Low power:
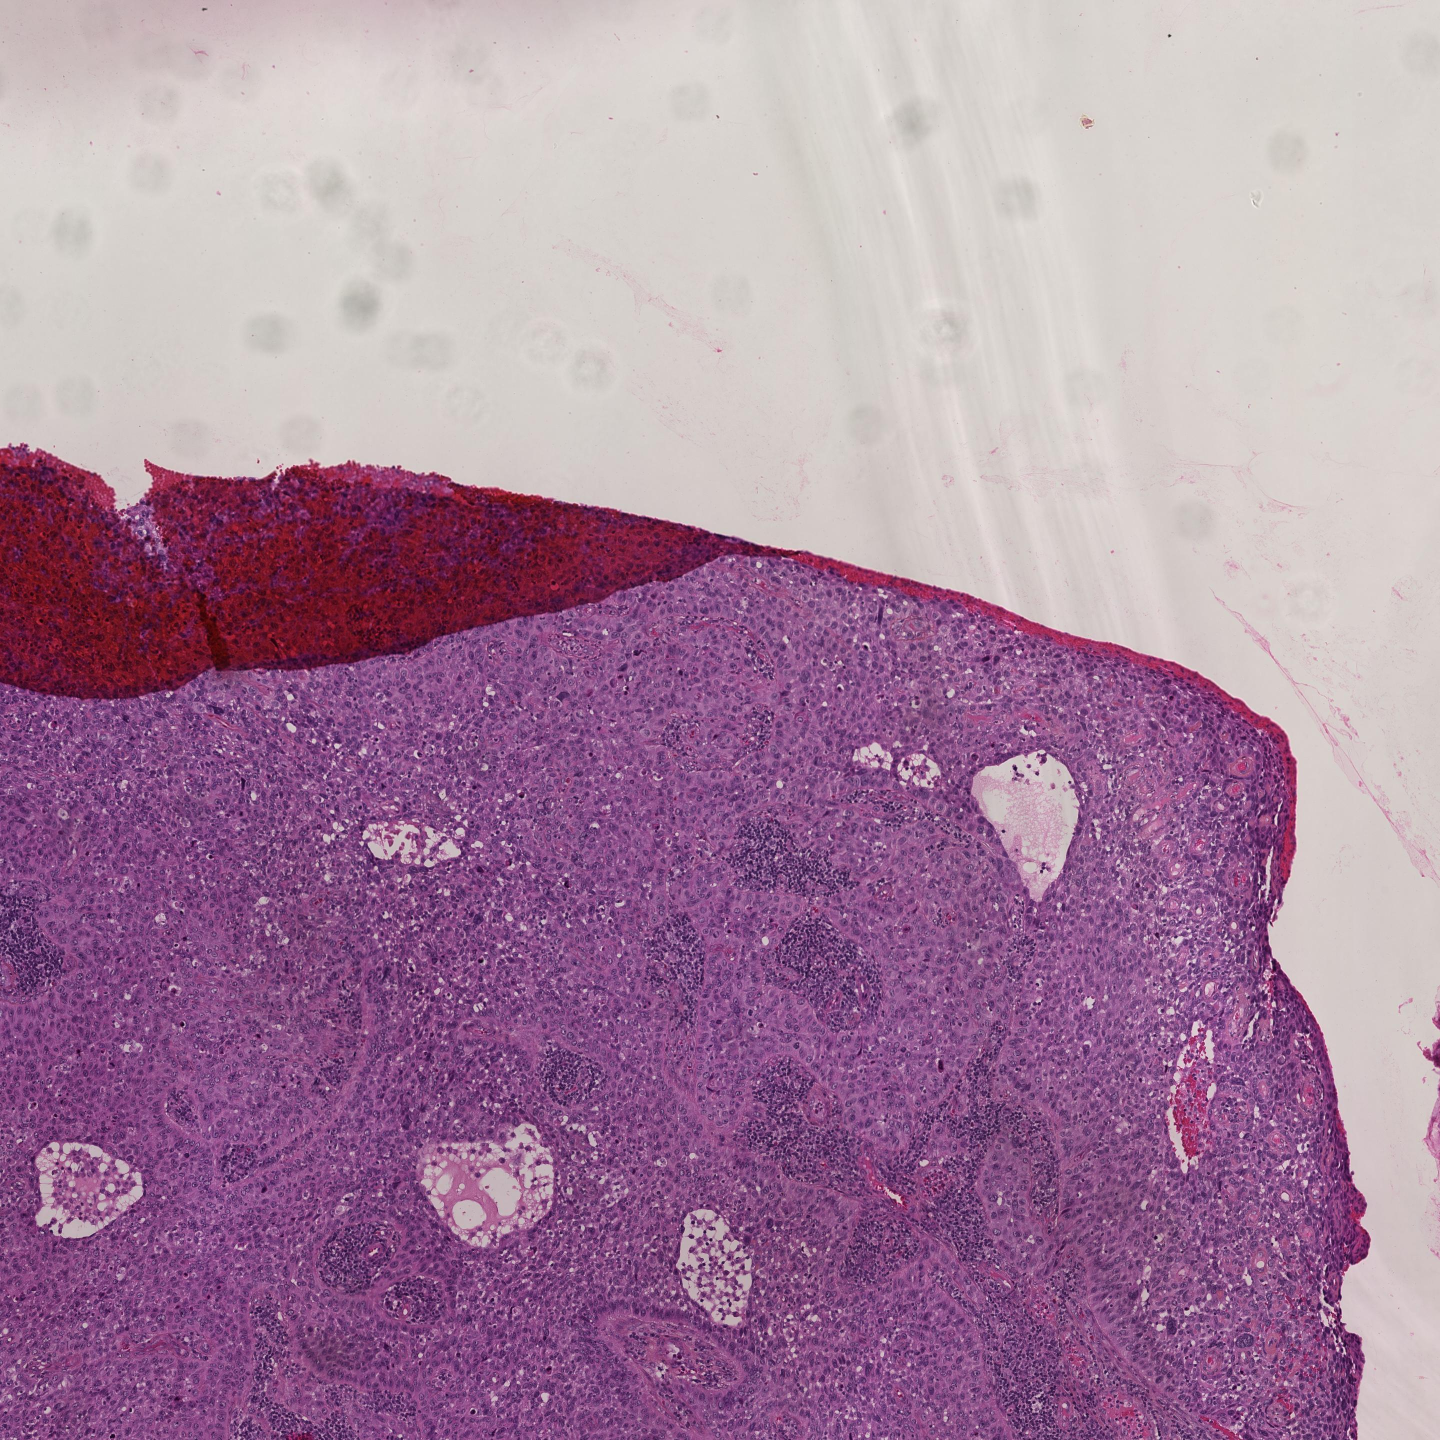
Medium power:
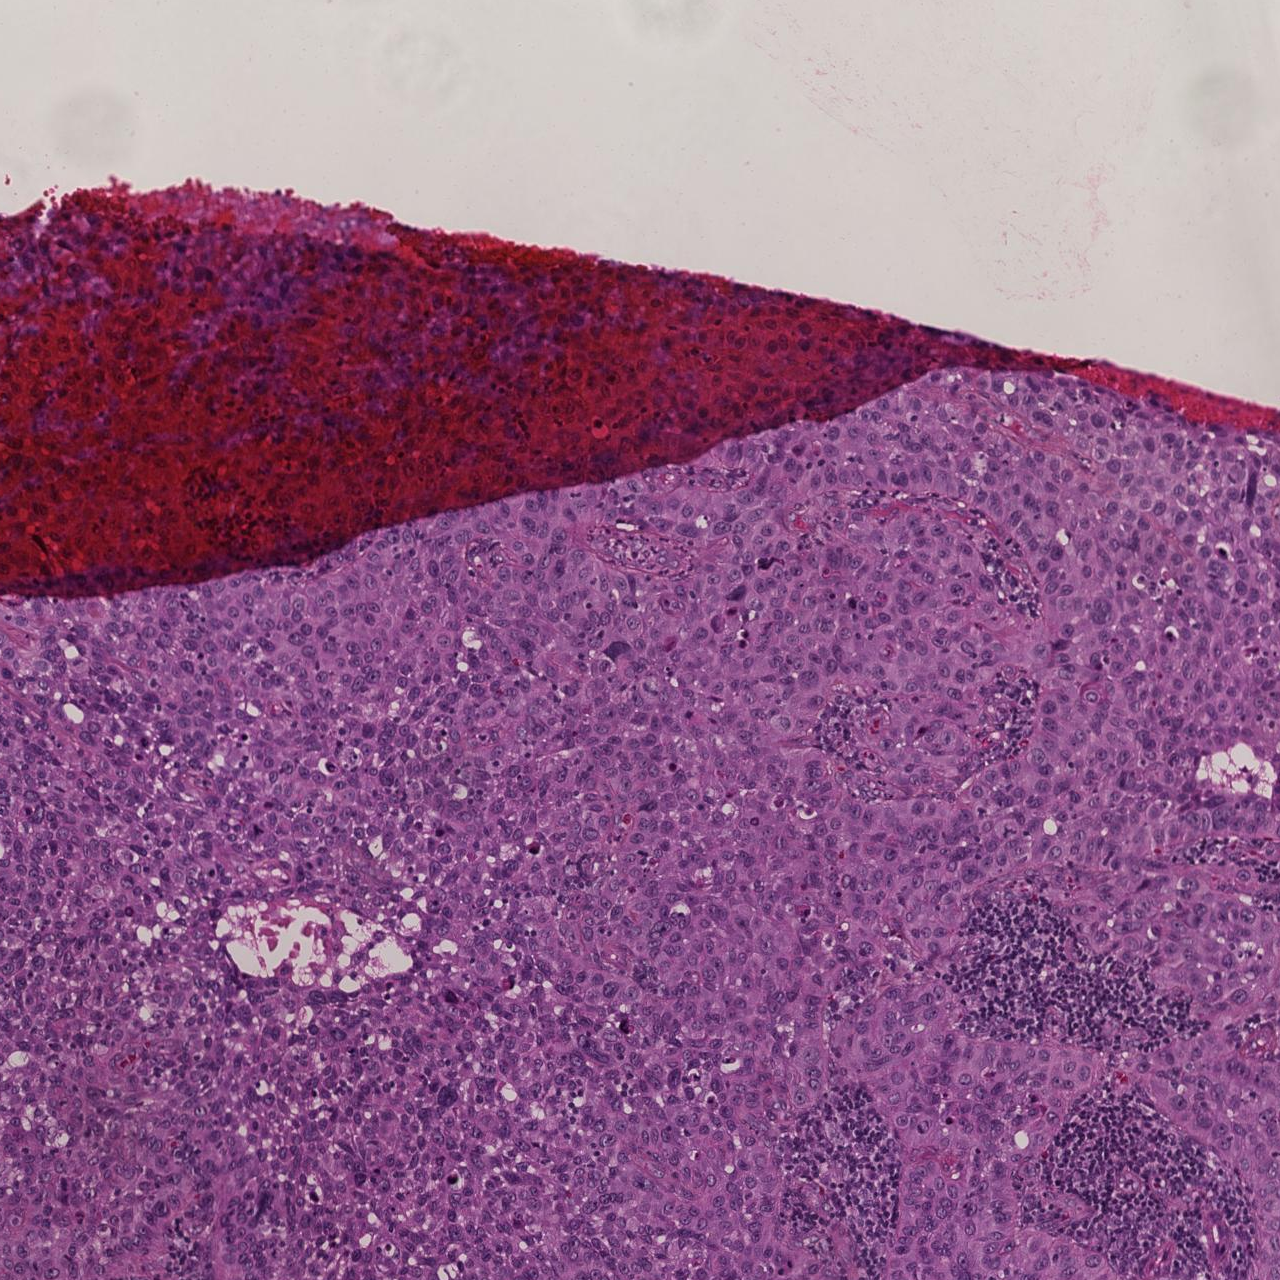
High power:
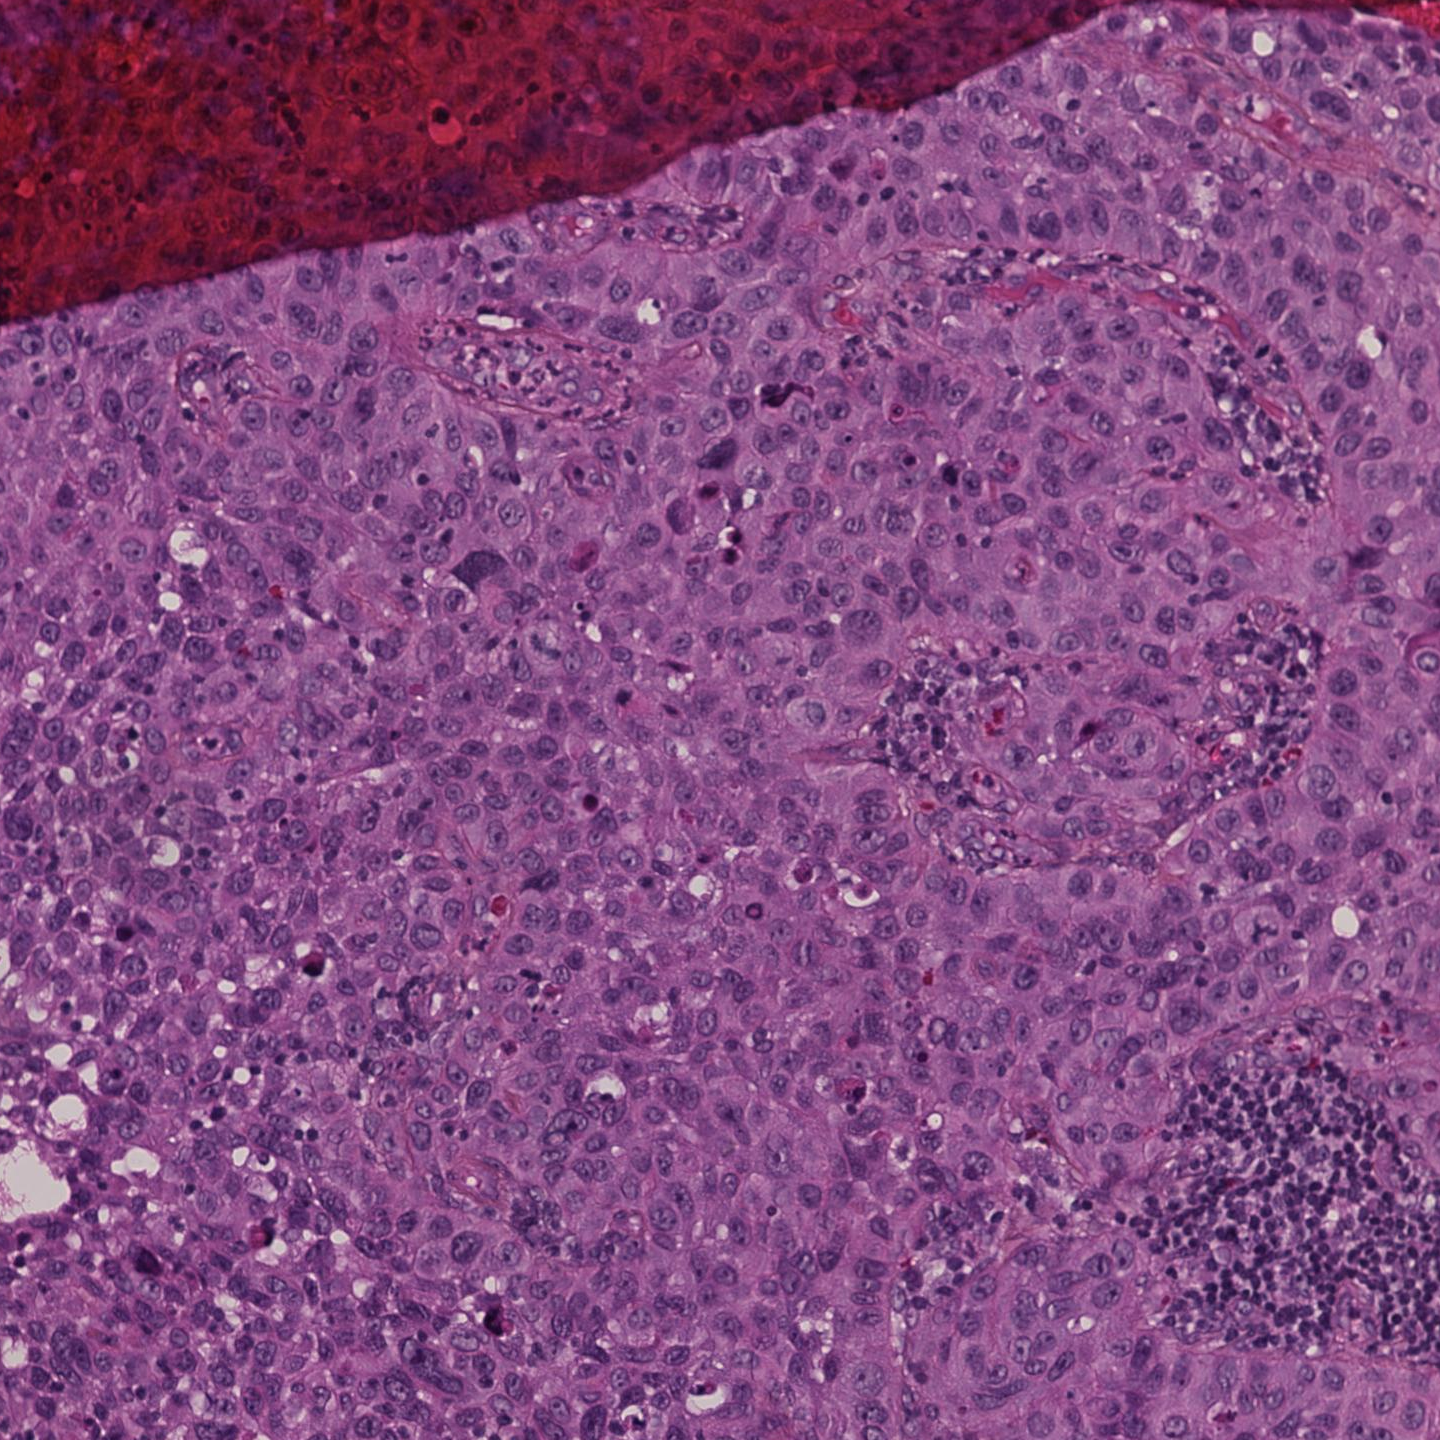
Biopsy of the uterine cervix.
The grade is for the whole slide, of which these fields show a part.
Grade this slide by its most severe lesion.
Most severe finding on the slide: invasive squamous carcinoma.